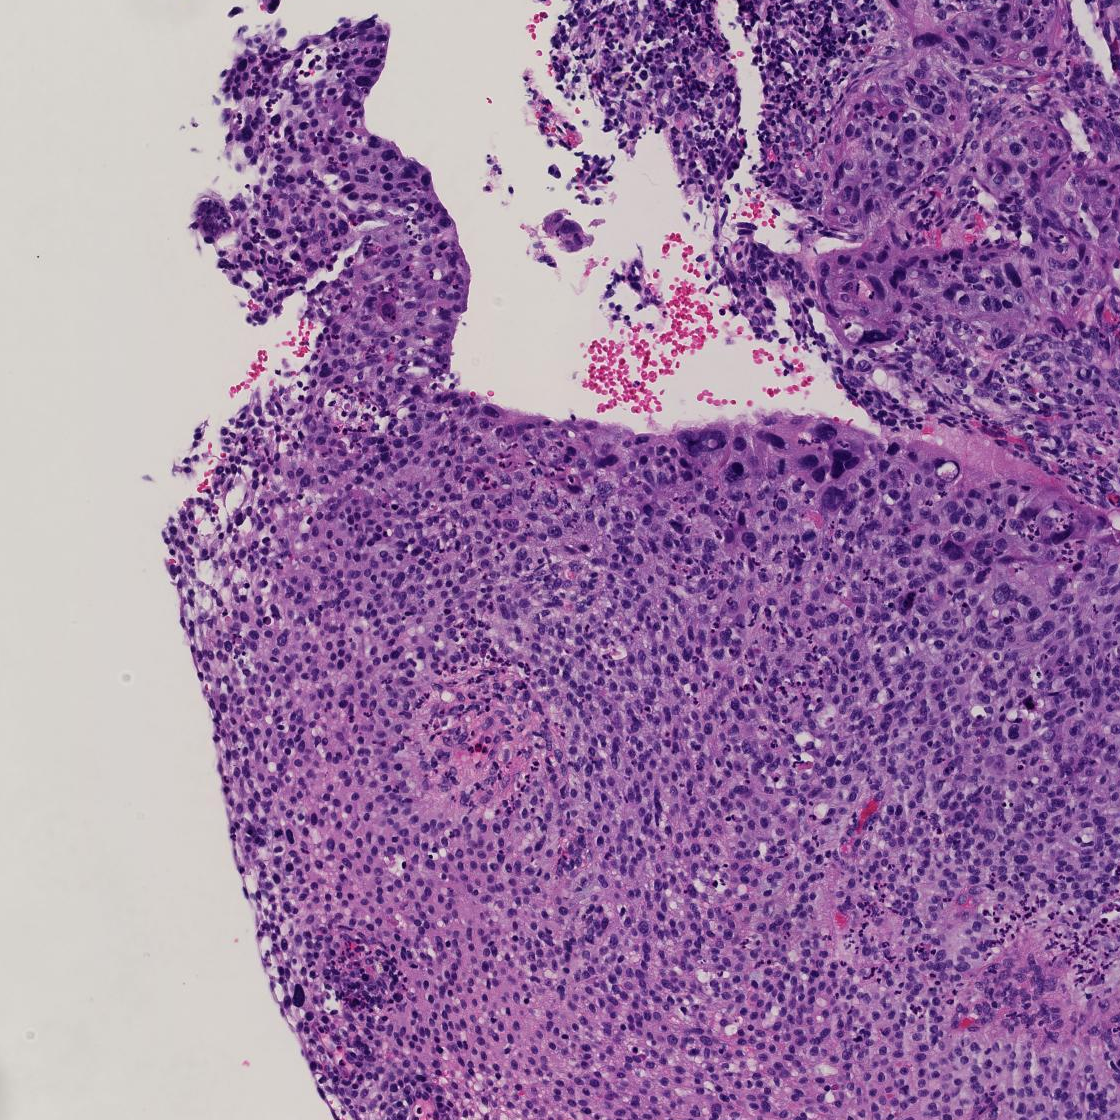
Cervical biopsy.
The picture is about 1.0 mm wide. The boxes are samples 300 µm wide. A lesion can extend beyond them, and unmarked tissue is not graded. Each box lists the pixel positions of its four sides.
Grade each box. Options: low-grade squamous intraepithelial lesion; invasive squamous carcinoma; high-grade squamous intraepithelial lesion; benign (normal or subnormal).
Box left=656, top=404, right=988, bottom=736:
Invasive squamous carcinoma.